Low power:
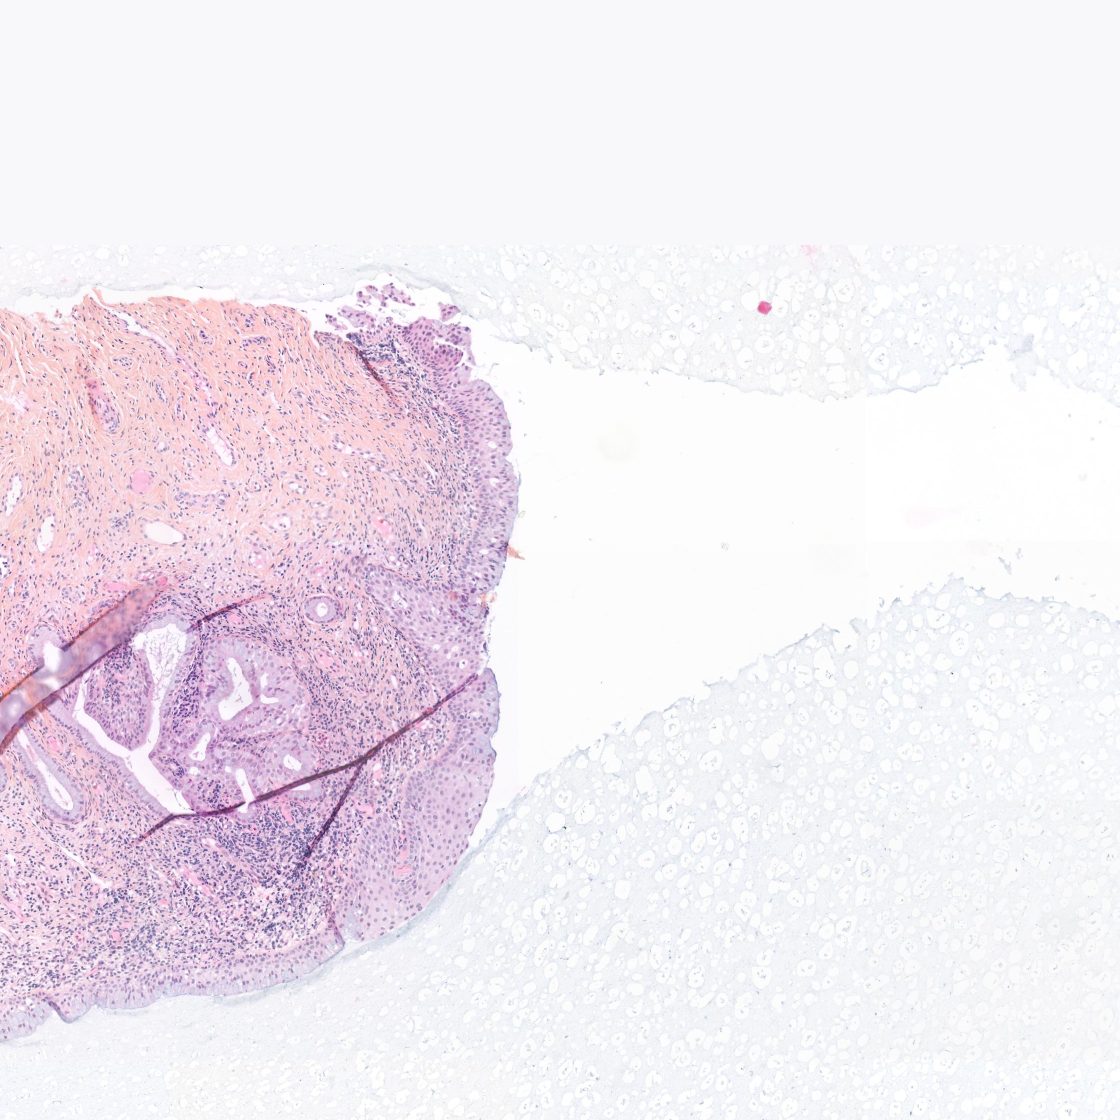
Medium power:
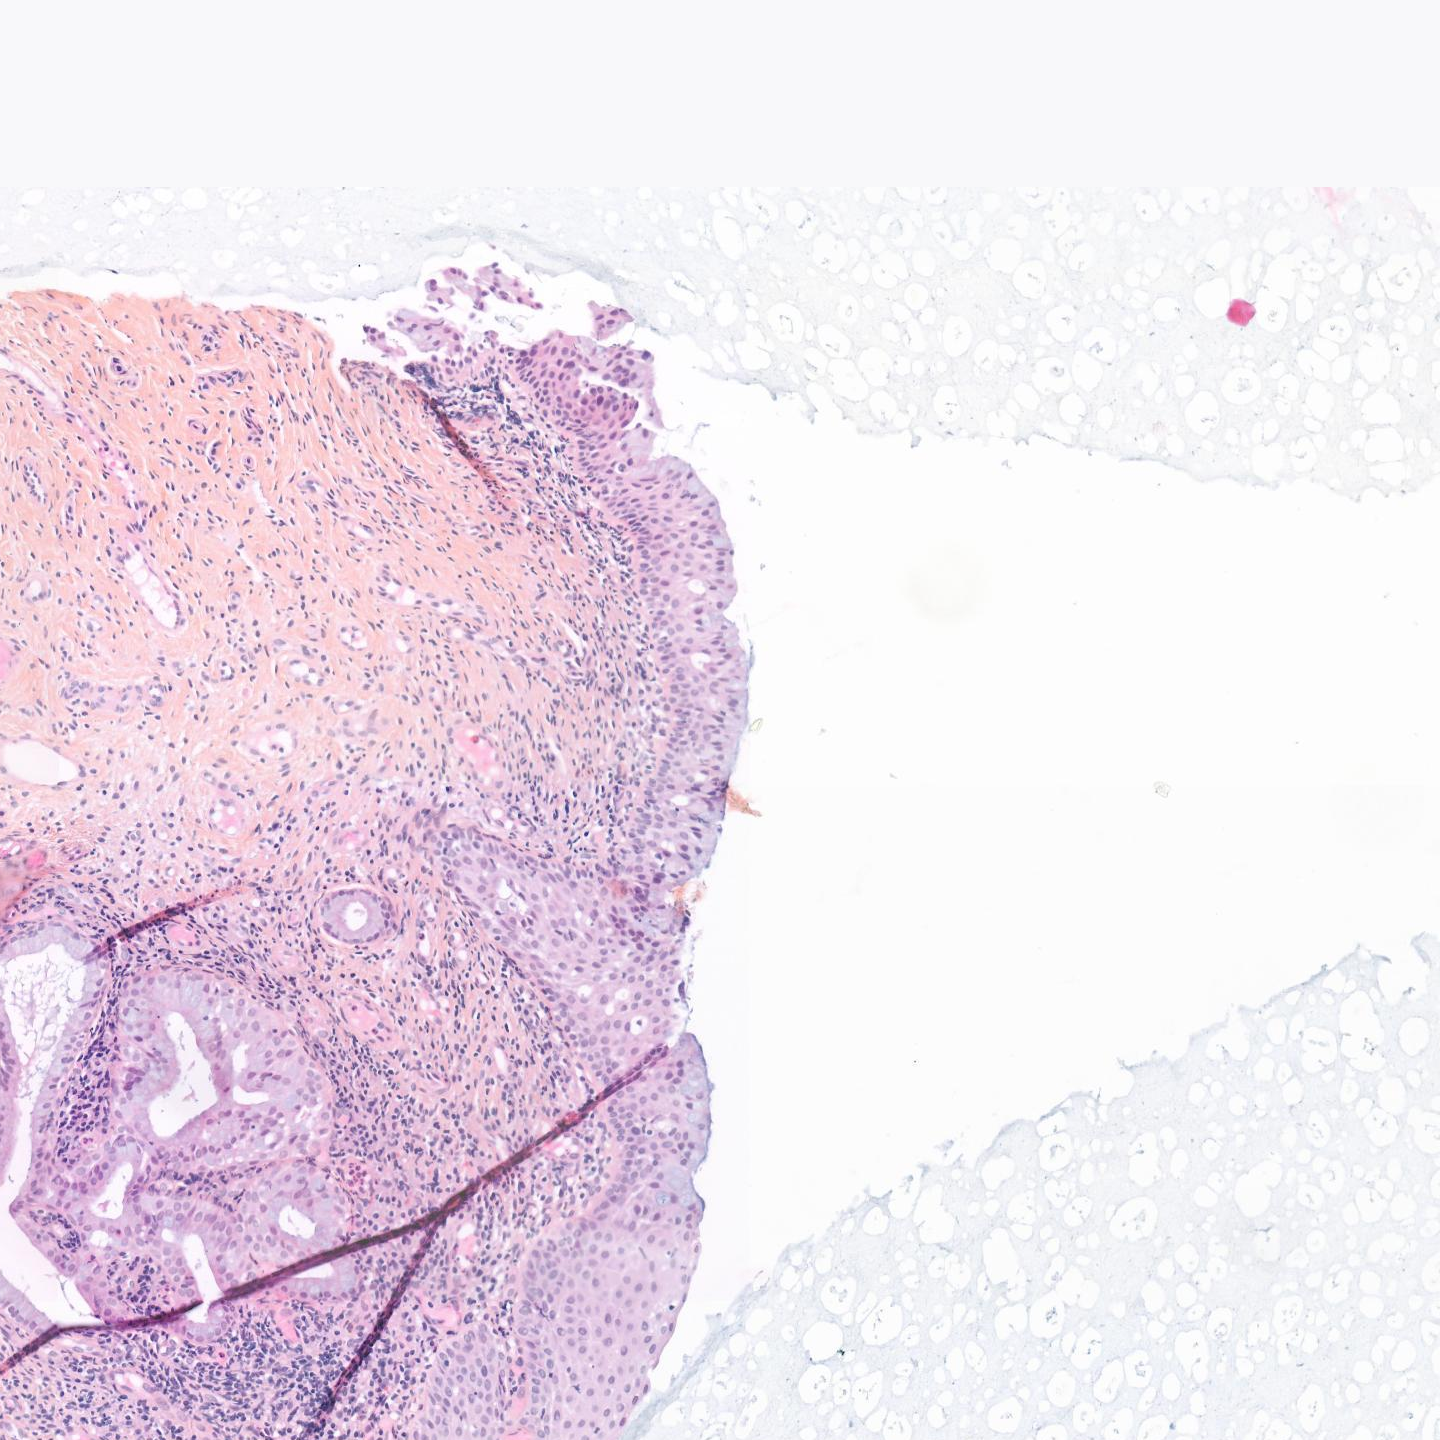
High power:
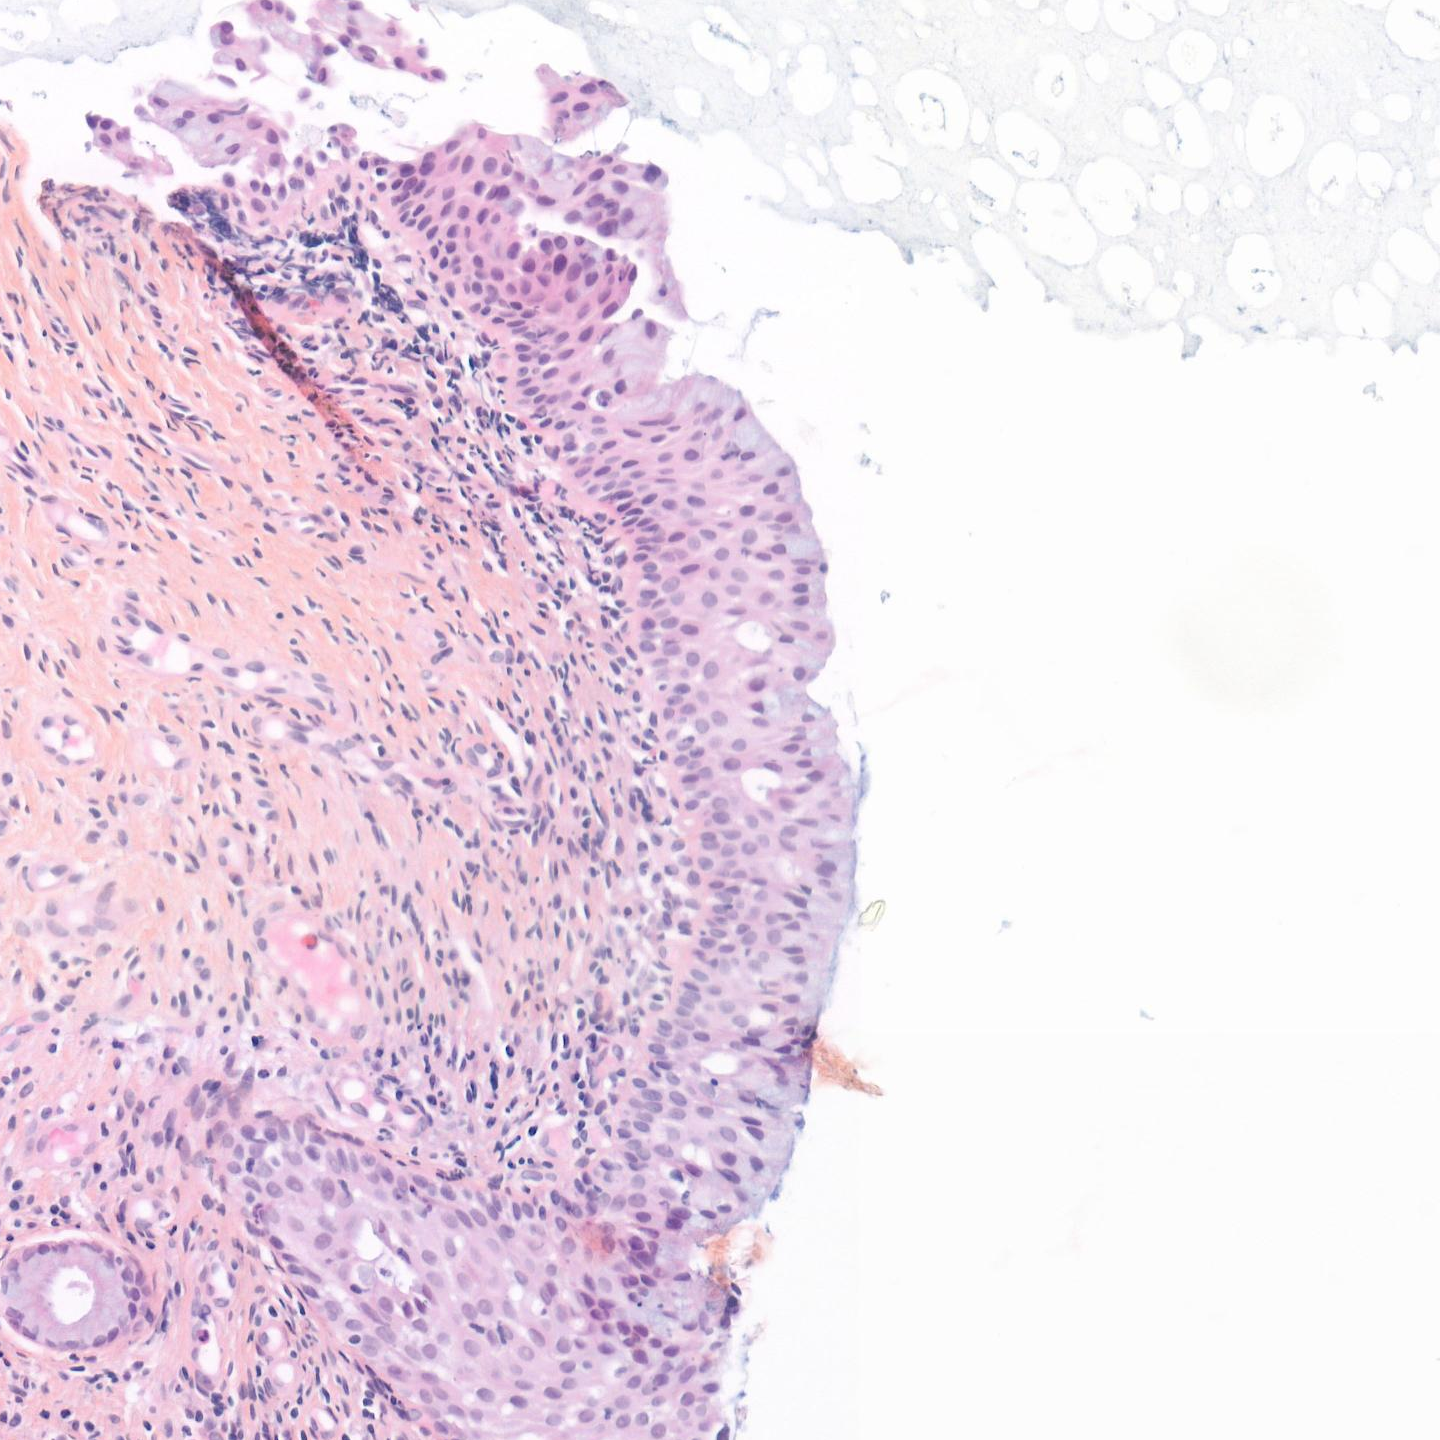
Biopsy of the uterine cervix.
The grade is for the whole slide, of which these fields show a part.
Benign.